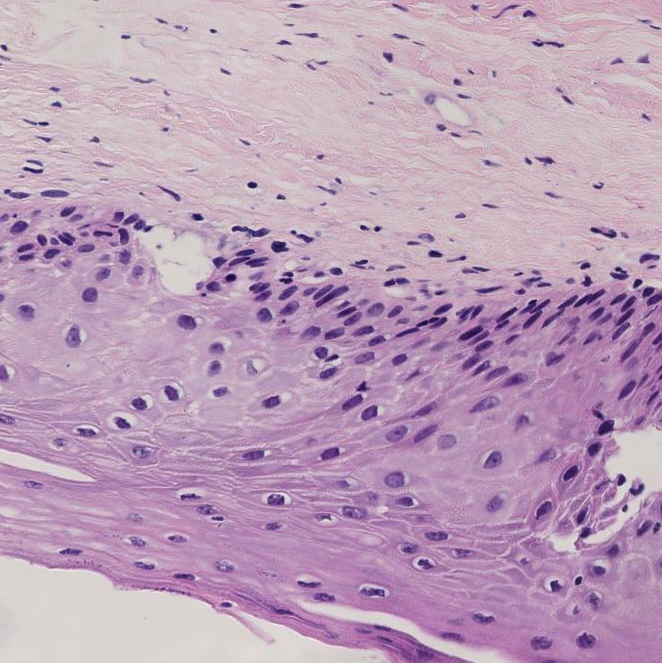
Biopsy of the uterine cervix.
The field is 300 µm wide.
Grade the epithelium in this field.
Benign (normal or subnormal).